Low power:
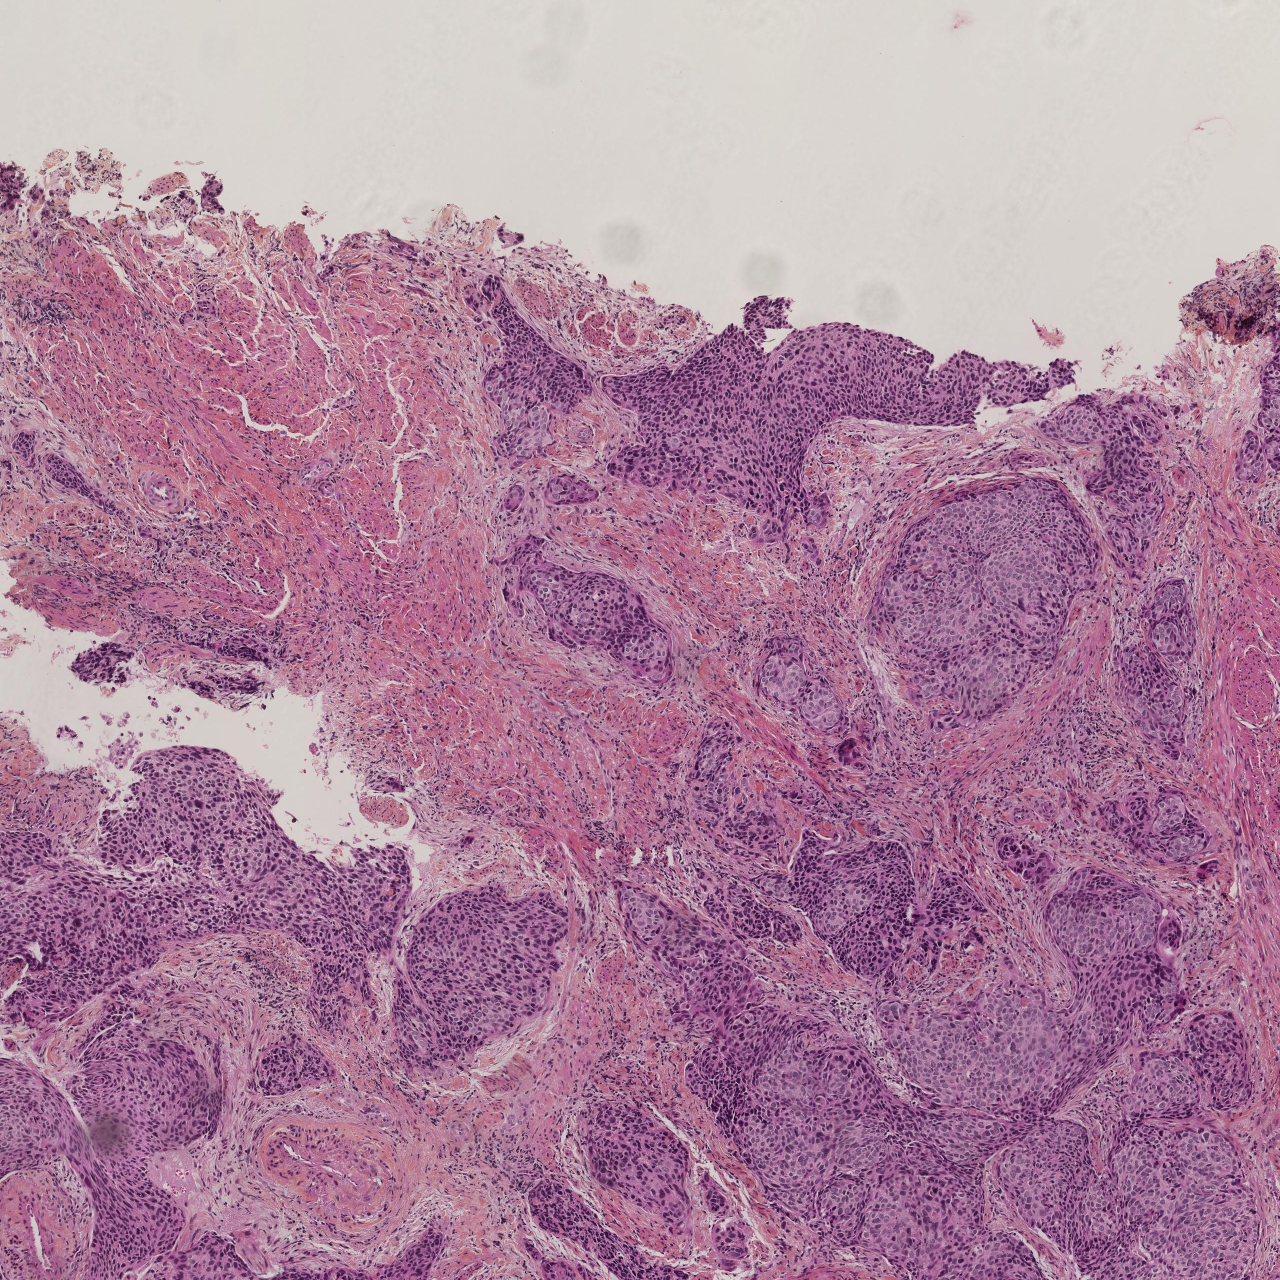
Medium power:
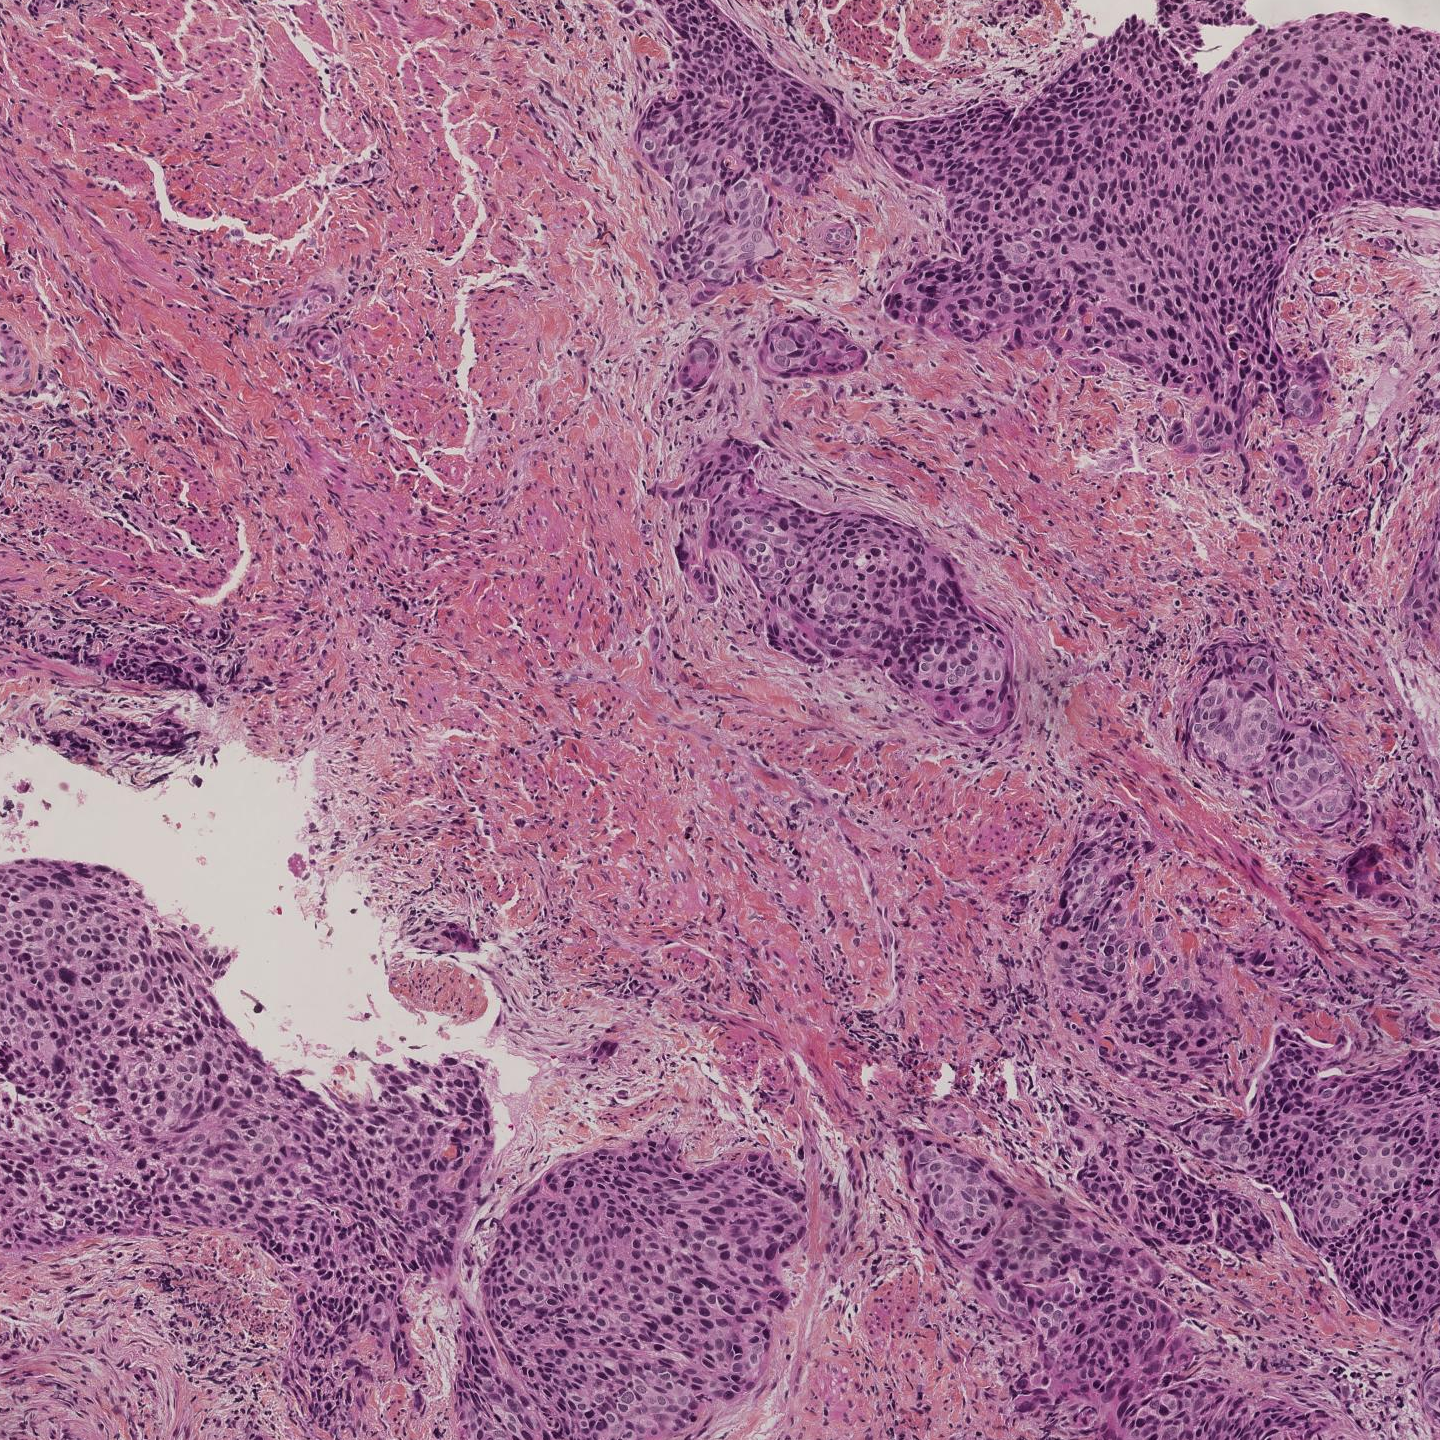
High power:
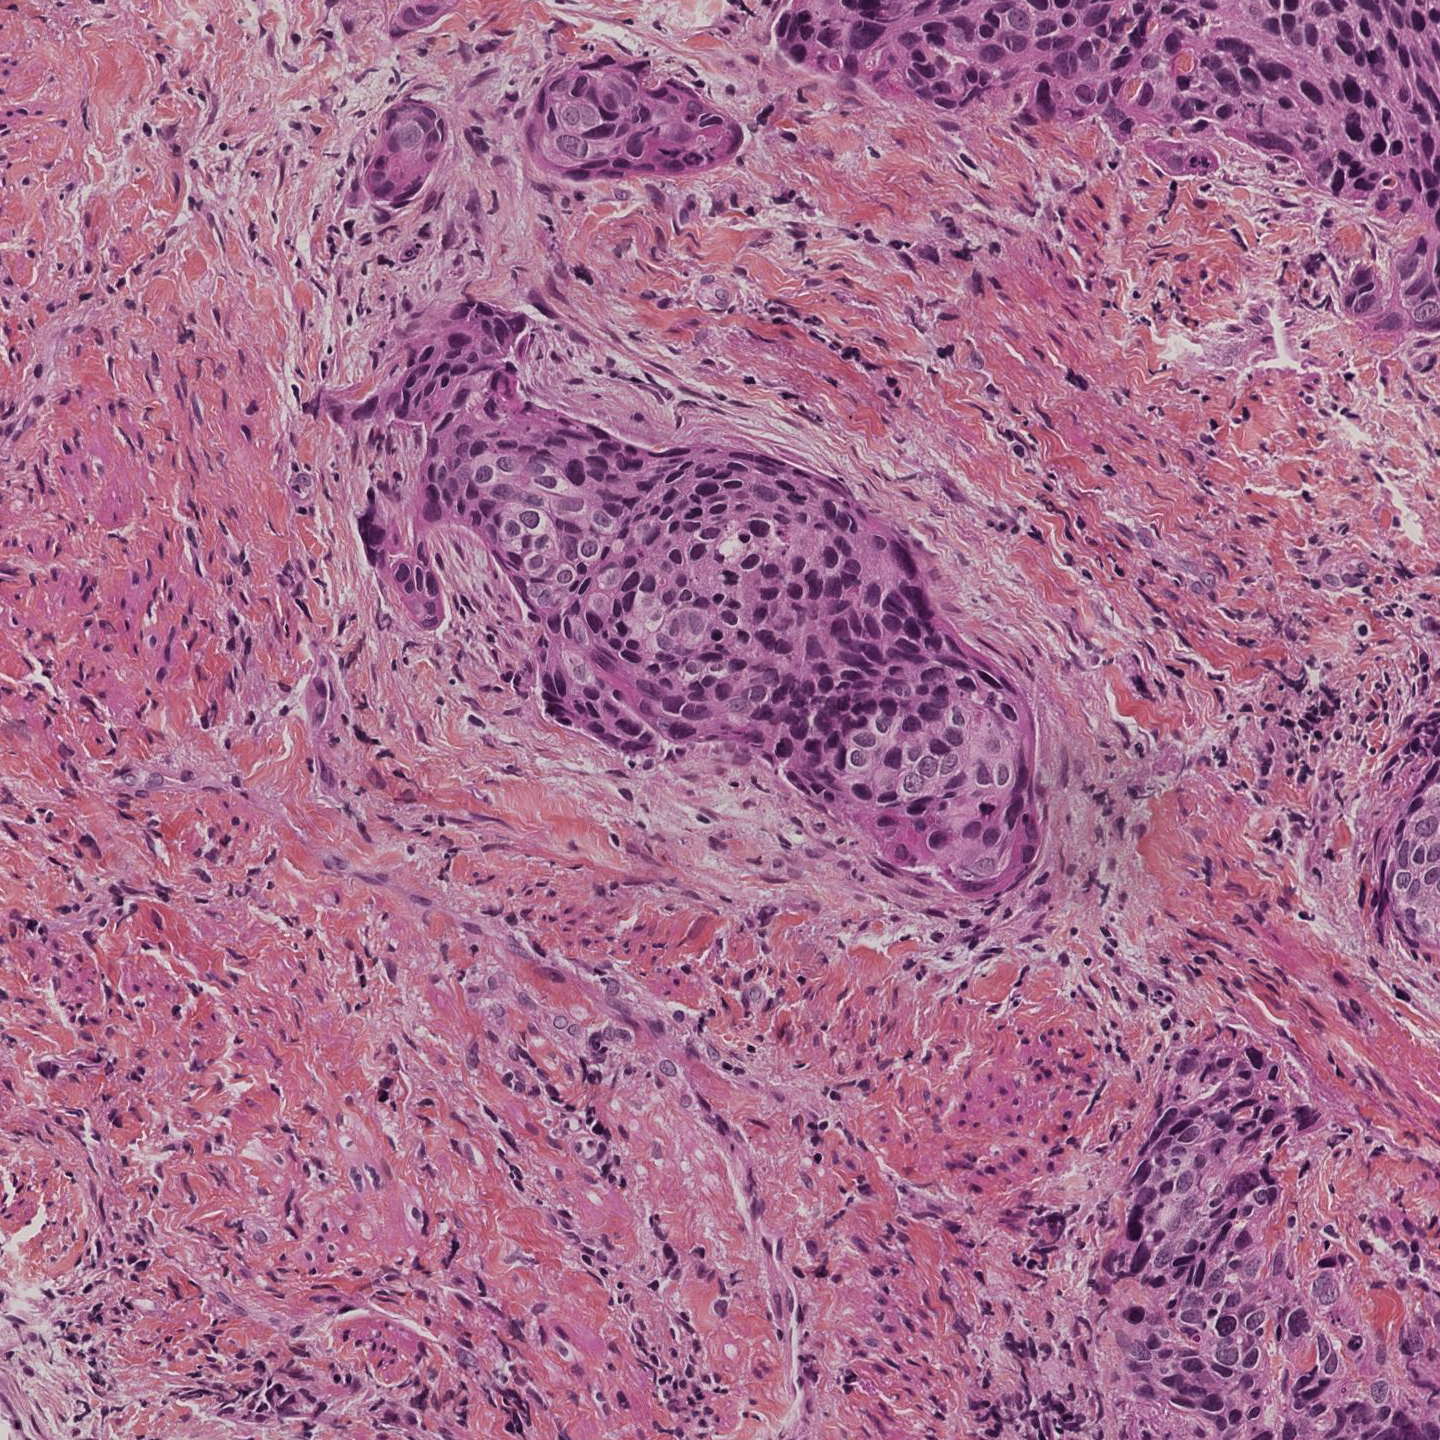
Cervical biopsy.
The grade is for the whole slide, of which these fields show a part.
Invasive cancer (squamous carcinoma).